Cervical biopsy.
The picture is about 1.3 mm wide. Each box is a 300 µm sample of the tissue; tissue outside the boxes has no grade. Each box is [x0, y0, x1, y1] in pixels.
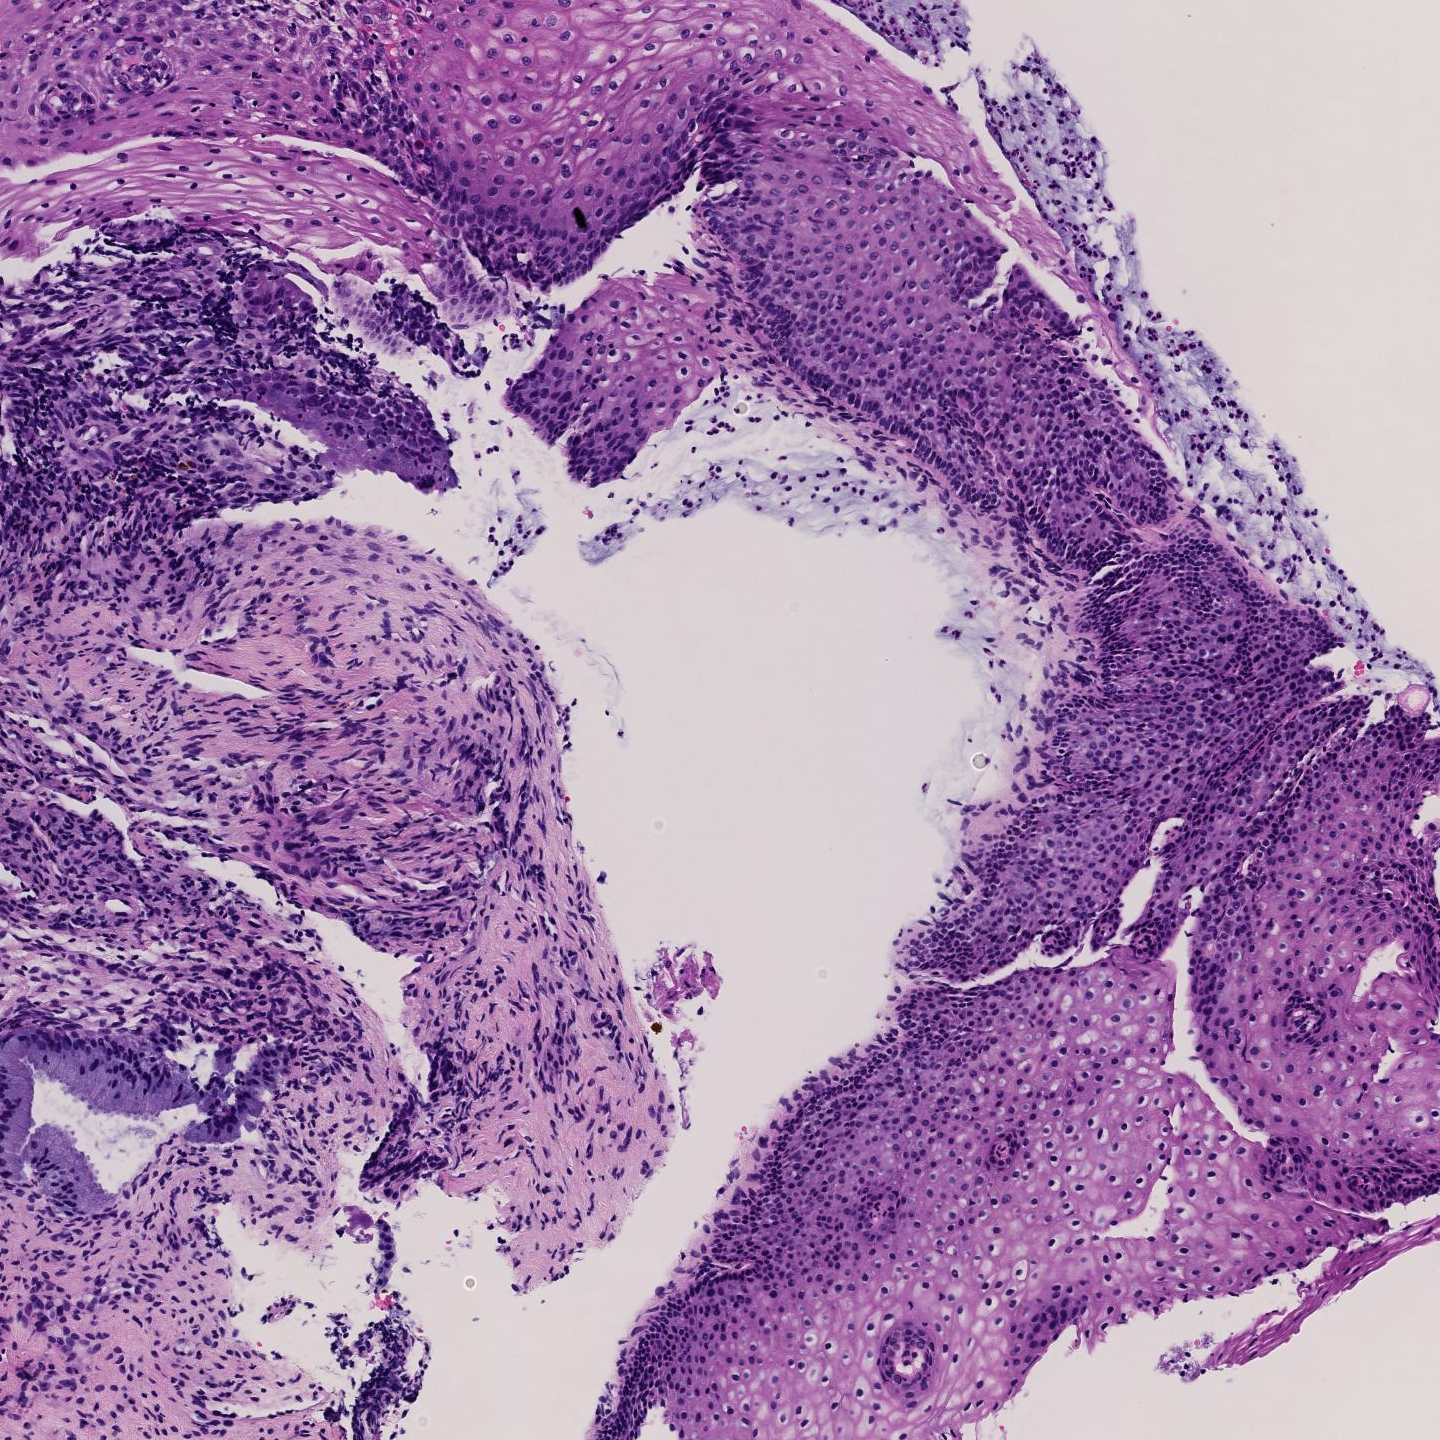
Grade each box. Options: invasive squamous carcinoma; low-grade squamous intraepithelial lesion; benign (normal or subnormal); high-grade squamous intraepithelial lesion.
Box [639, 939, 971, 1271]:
Benign (normal or subnormal).
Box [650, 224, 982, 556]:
Benign (normal or subnormal).